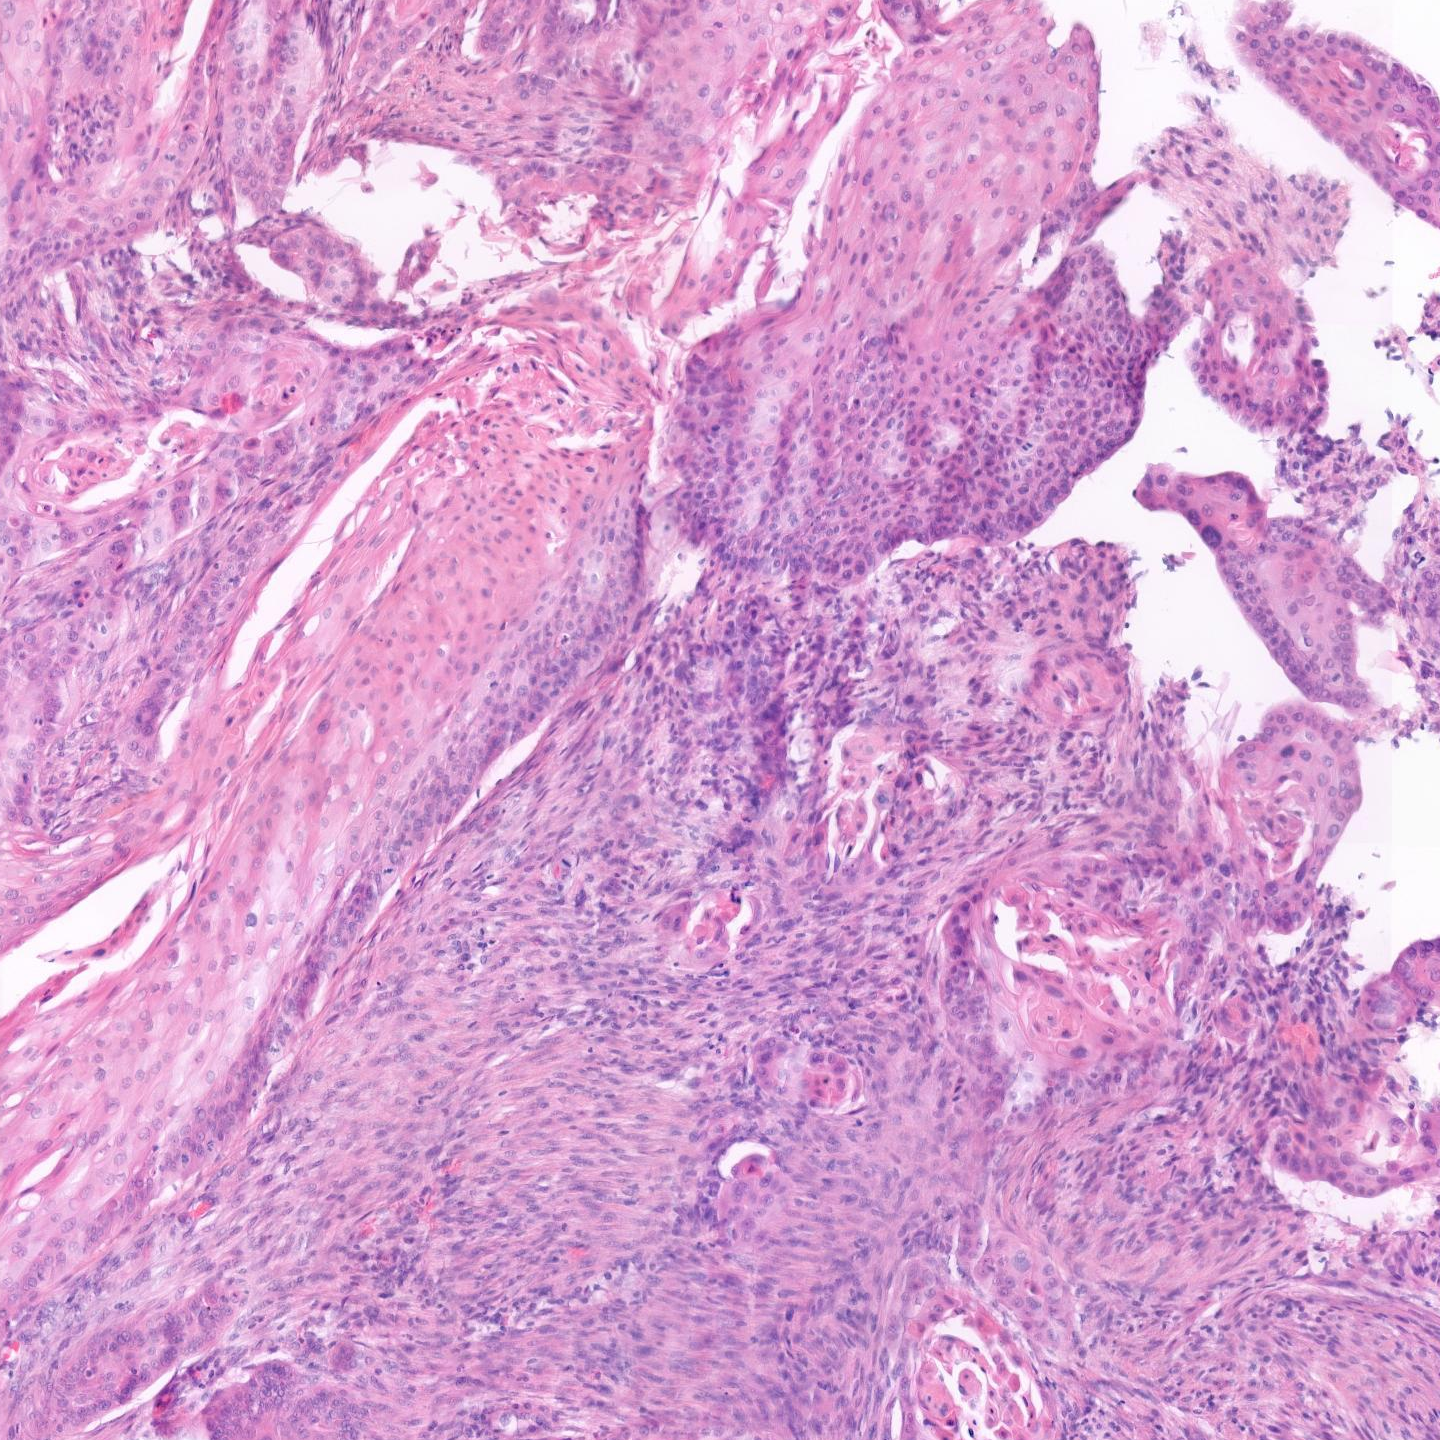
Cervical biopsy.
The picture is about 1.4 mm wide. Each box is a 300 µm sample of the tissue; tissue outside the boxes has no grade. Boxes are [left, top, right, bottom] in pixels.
Invasive squamous carcinoma: [690, 516, 1000, 826]